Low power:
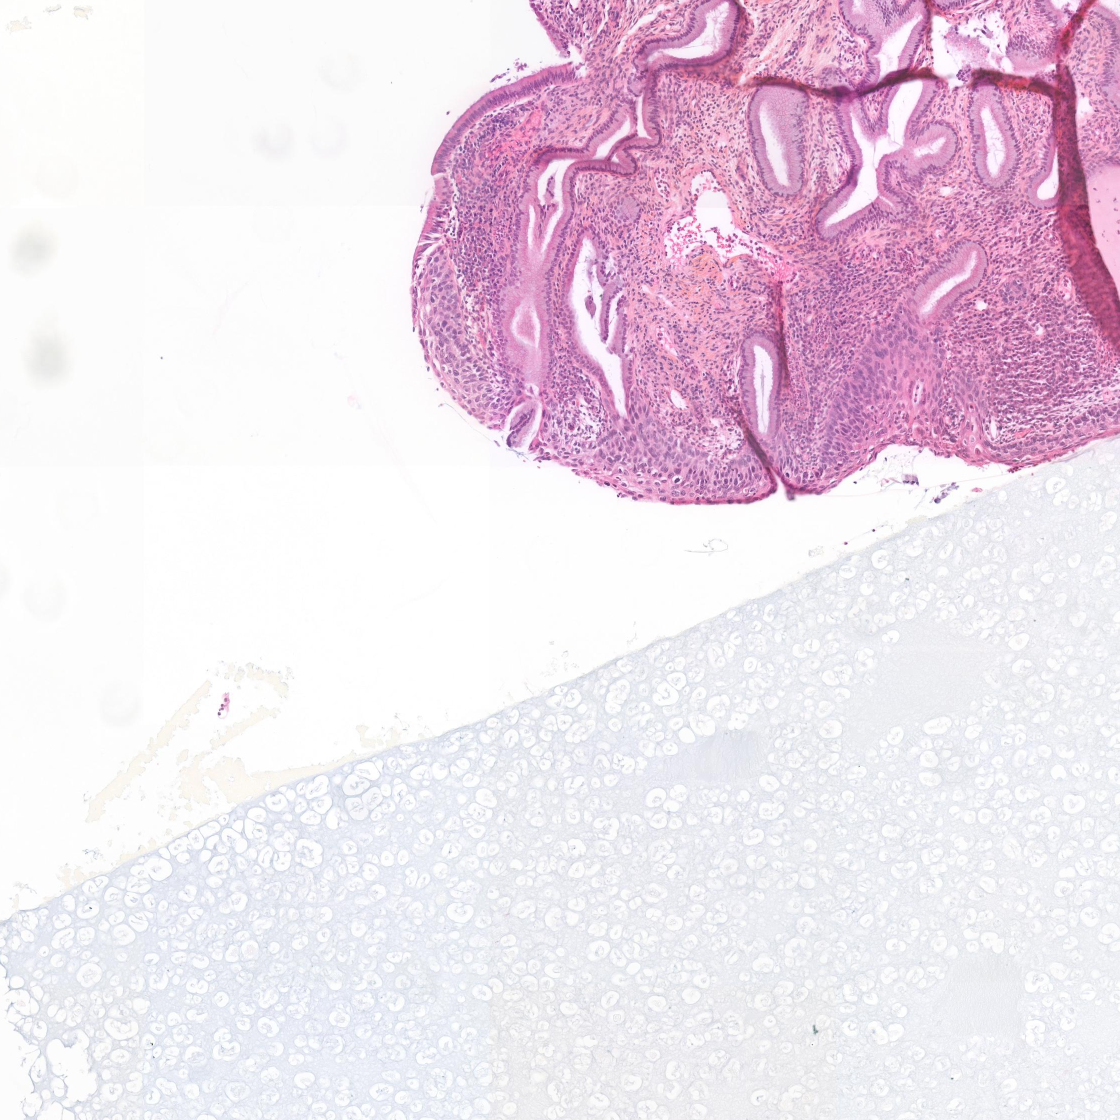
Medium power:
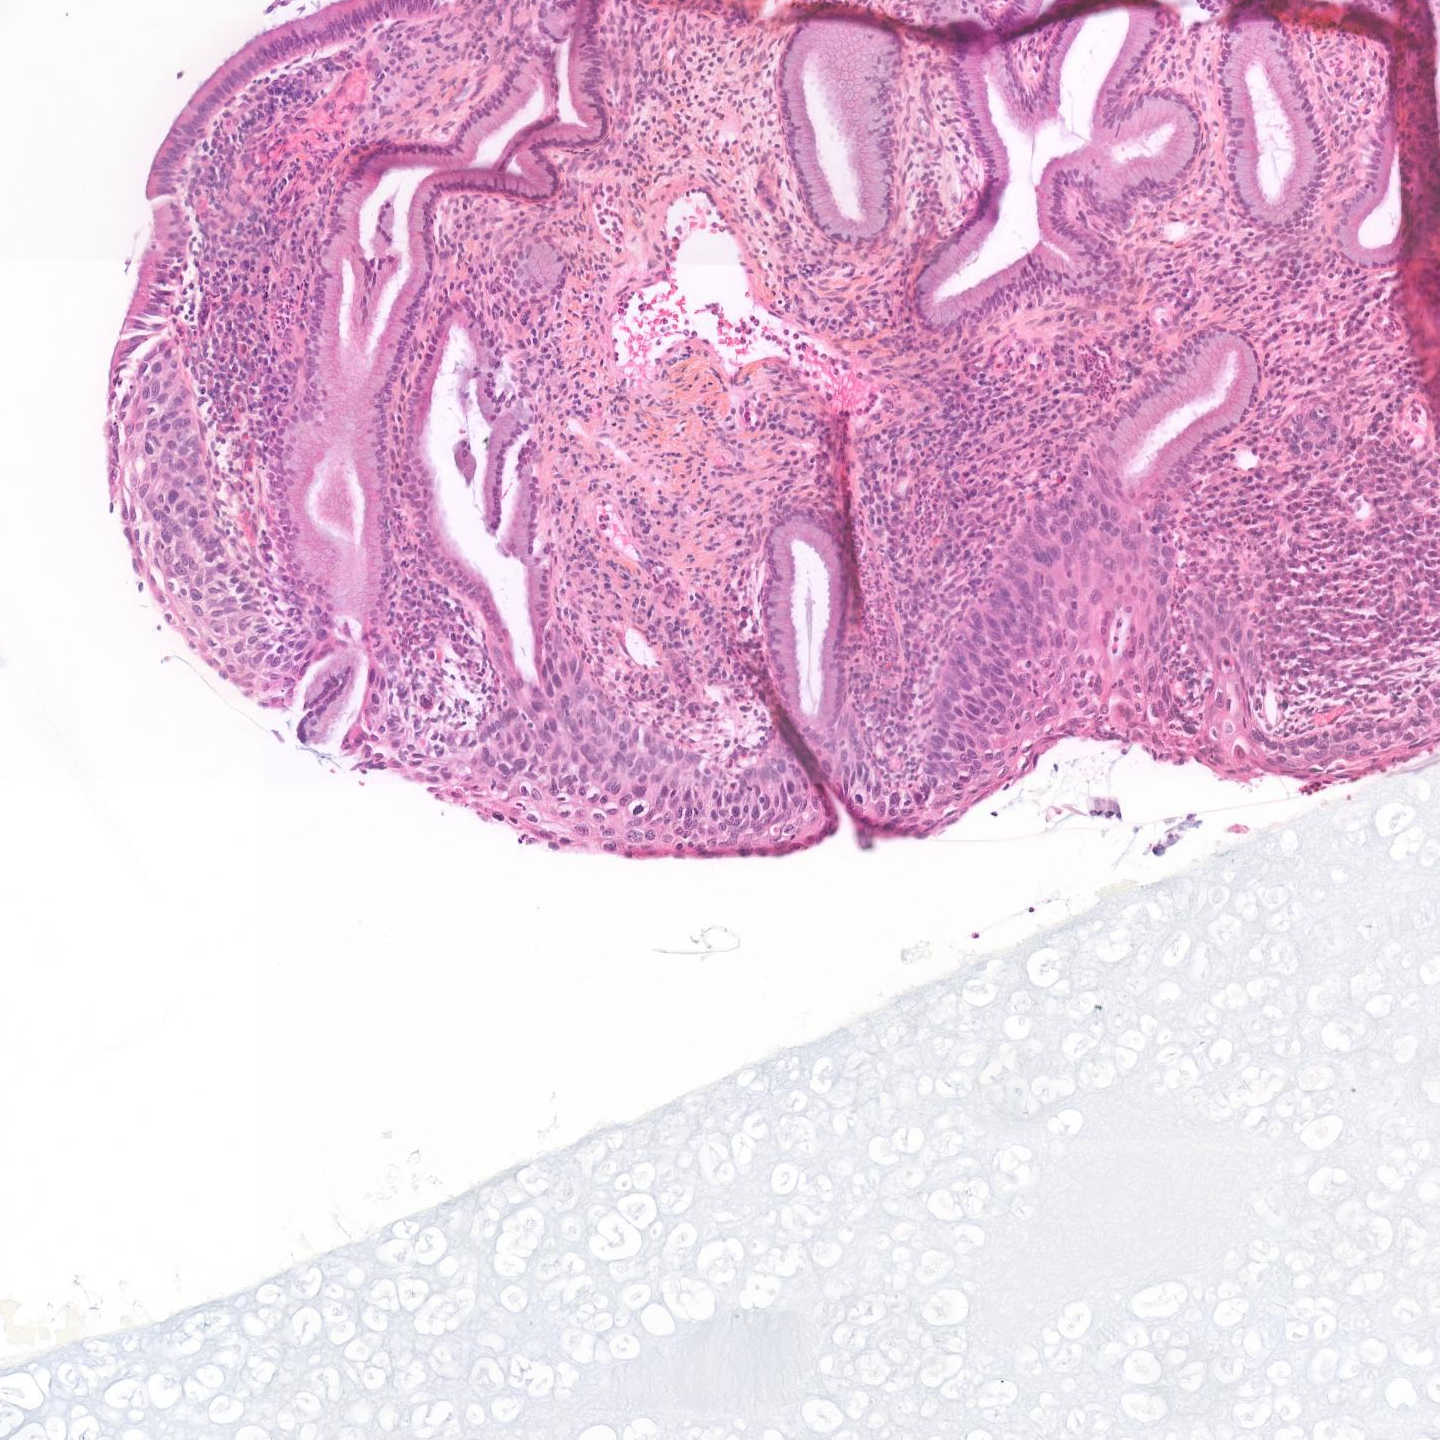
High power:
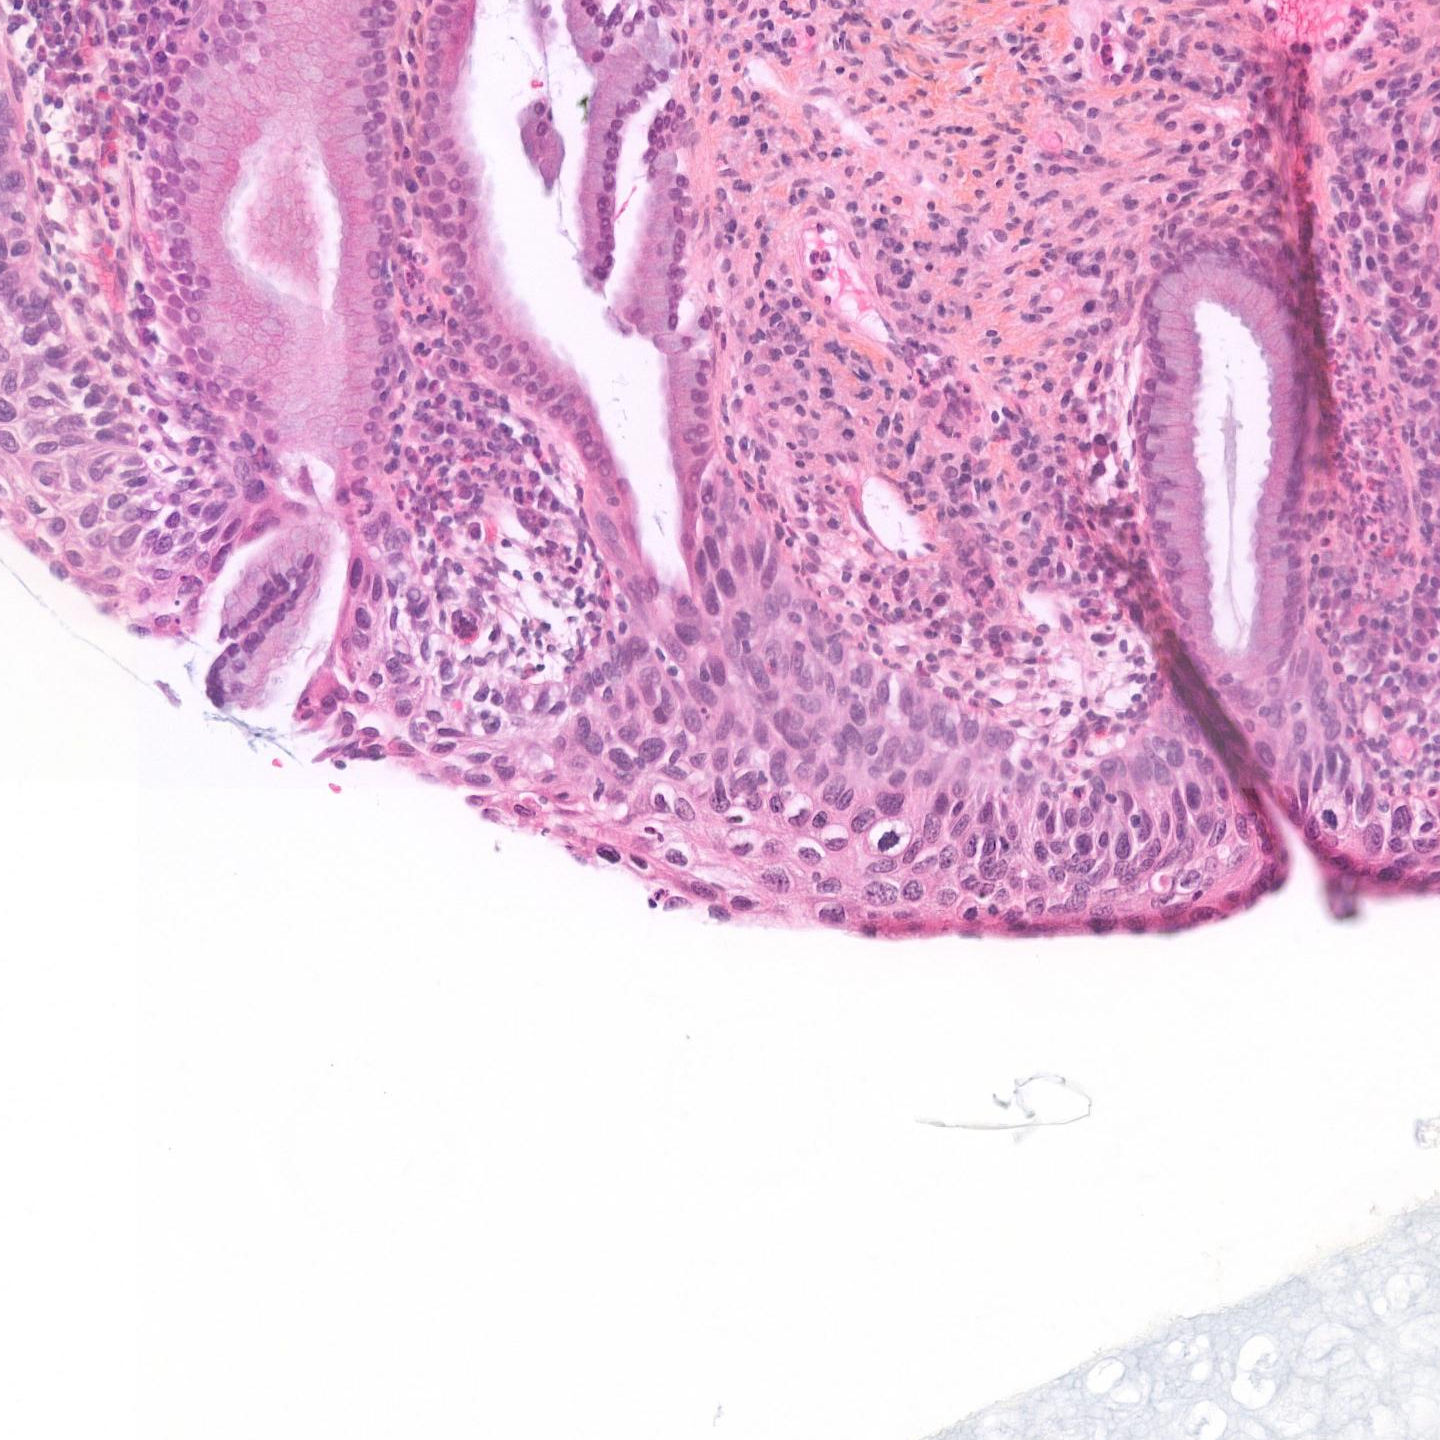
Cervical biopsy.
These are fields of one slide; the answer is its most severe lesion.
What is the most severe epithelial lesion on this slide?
HSIL (high-grade squamous intraepithelial lesion).